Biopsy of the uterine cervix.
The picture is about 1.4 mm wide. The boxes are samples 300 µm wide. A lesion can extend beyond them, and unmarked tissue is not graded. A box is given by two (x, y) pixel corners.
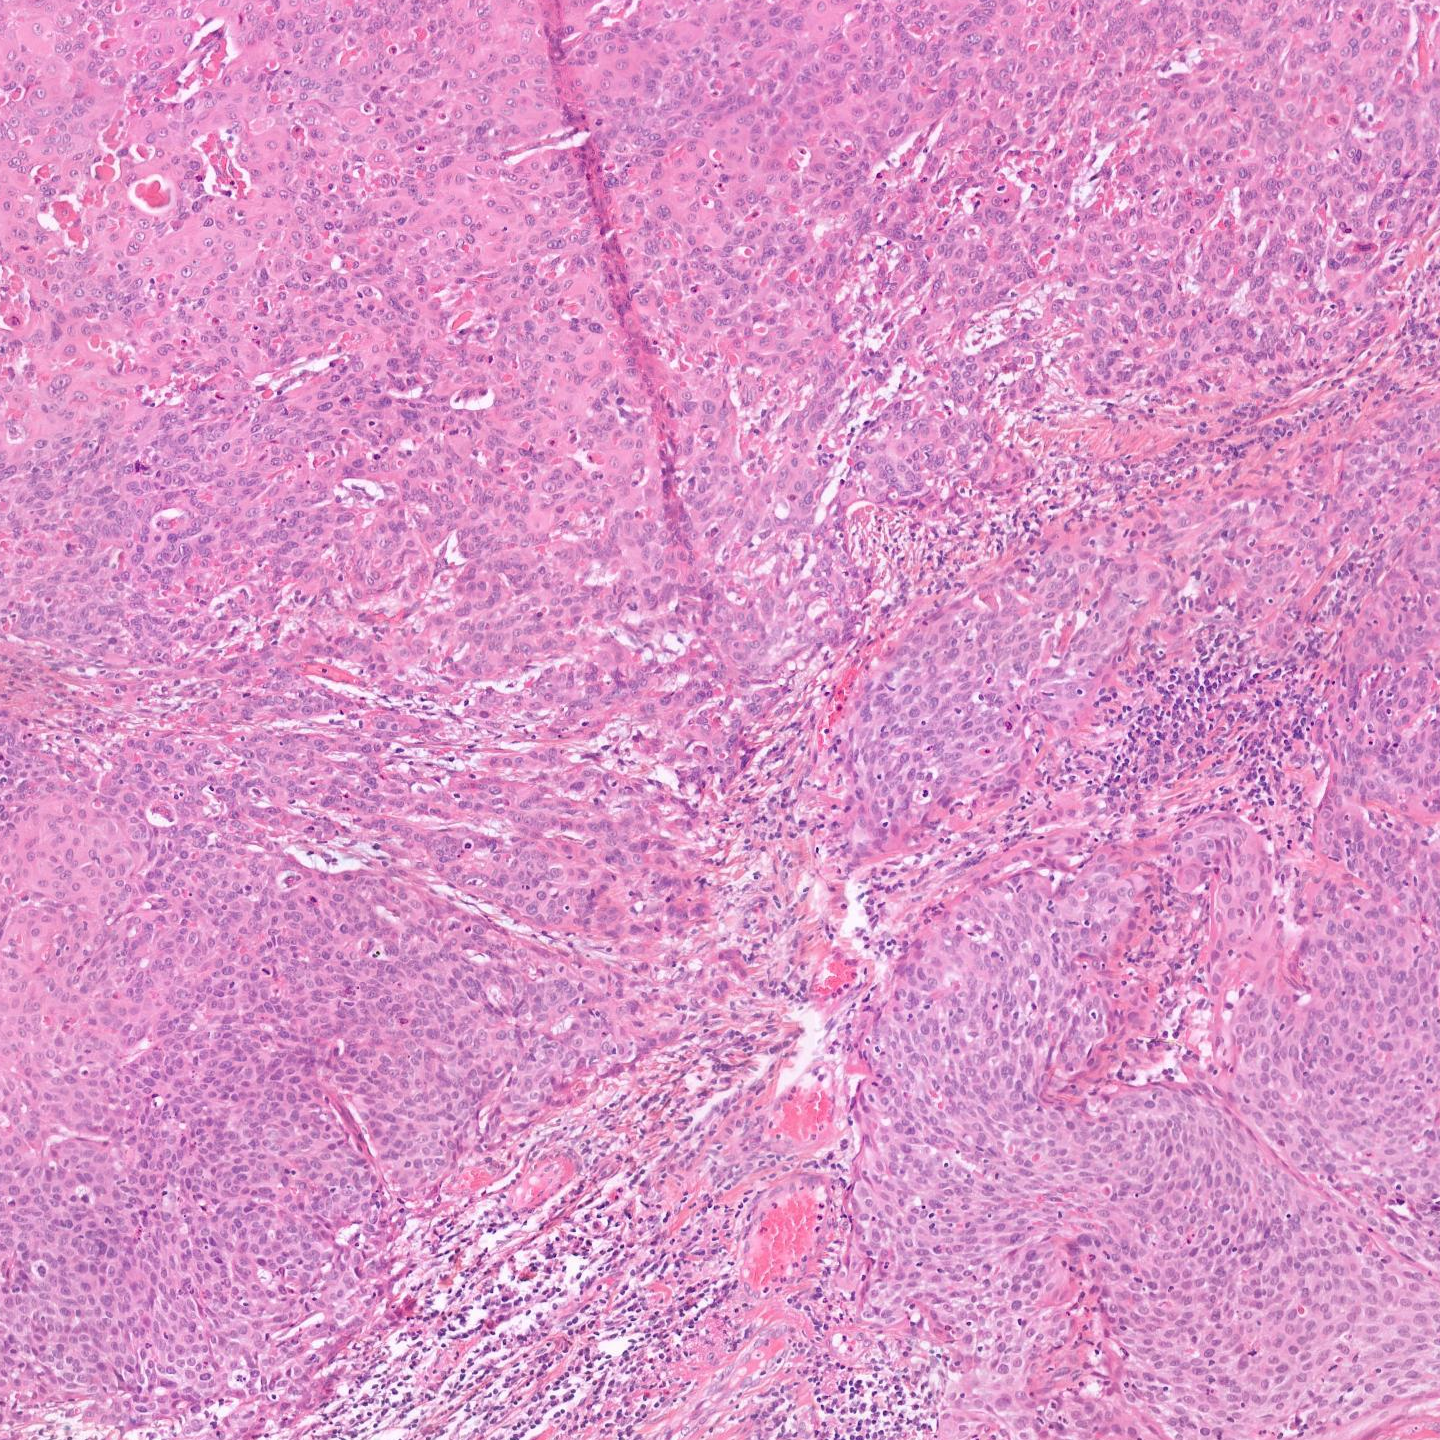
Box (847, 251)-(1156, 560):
Invasive cancer (squamous carcinoma).
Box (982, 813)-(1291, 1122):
Invasive cancer (squamous carcinoma).